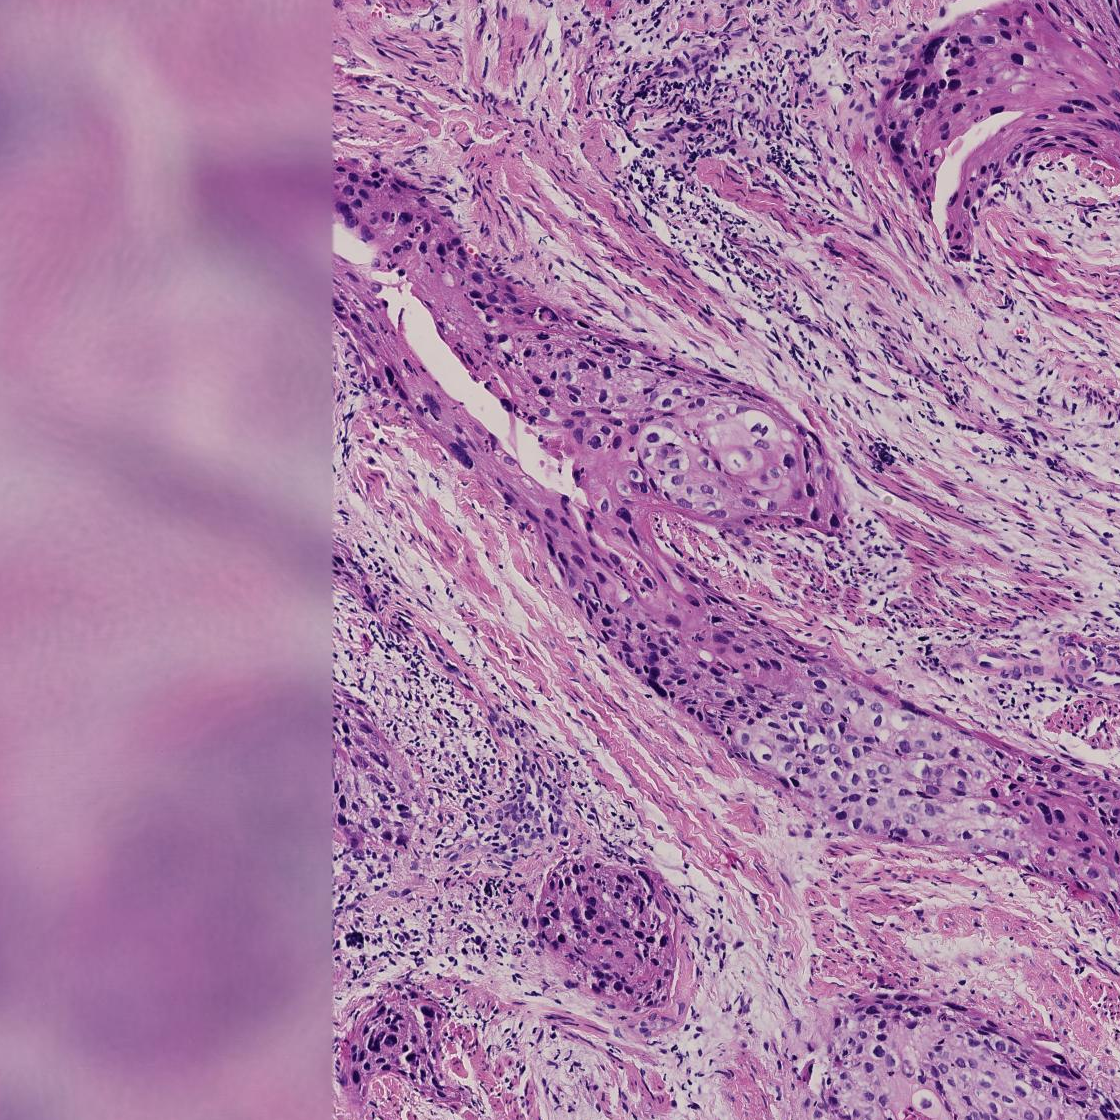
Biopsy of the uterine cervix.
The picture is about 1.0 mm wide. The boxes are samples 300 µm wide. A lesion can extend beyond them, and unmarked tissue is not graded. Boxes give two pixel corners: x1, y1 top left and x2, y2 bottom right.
Invasive squamous carcinoma: x1=616 y1=317 x2=947 y2=648; x1=519 y1=764 x2=851 y2=1095